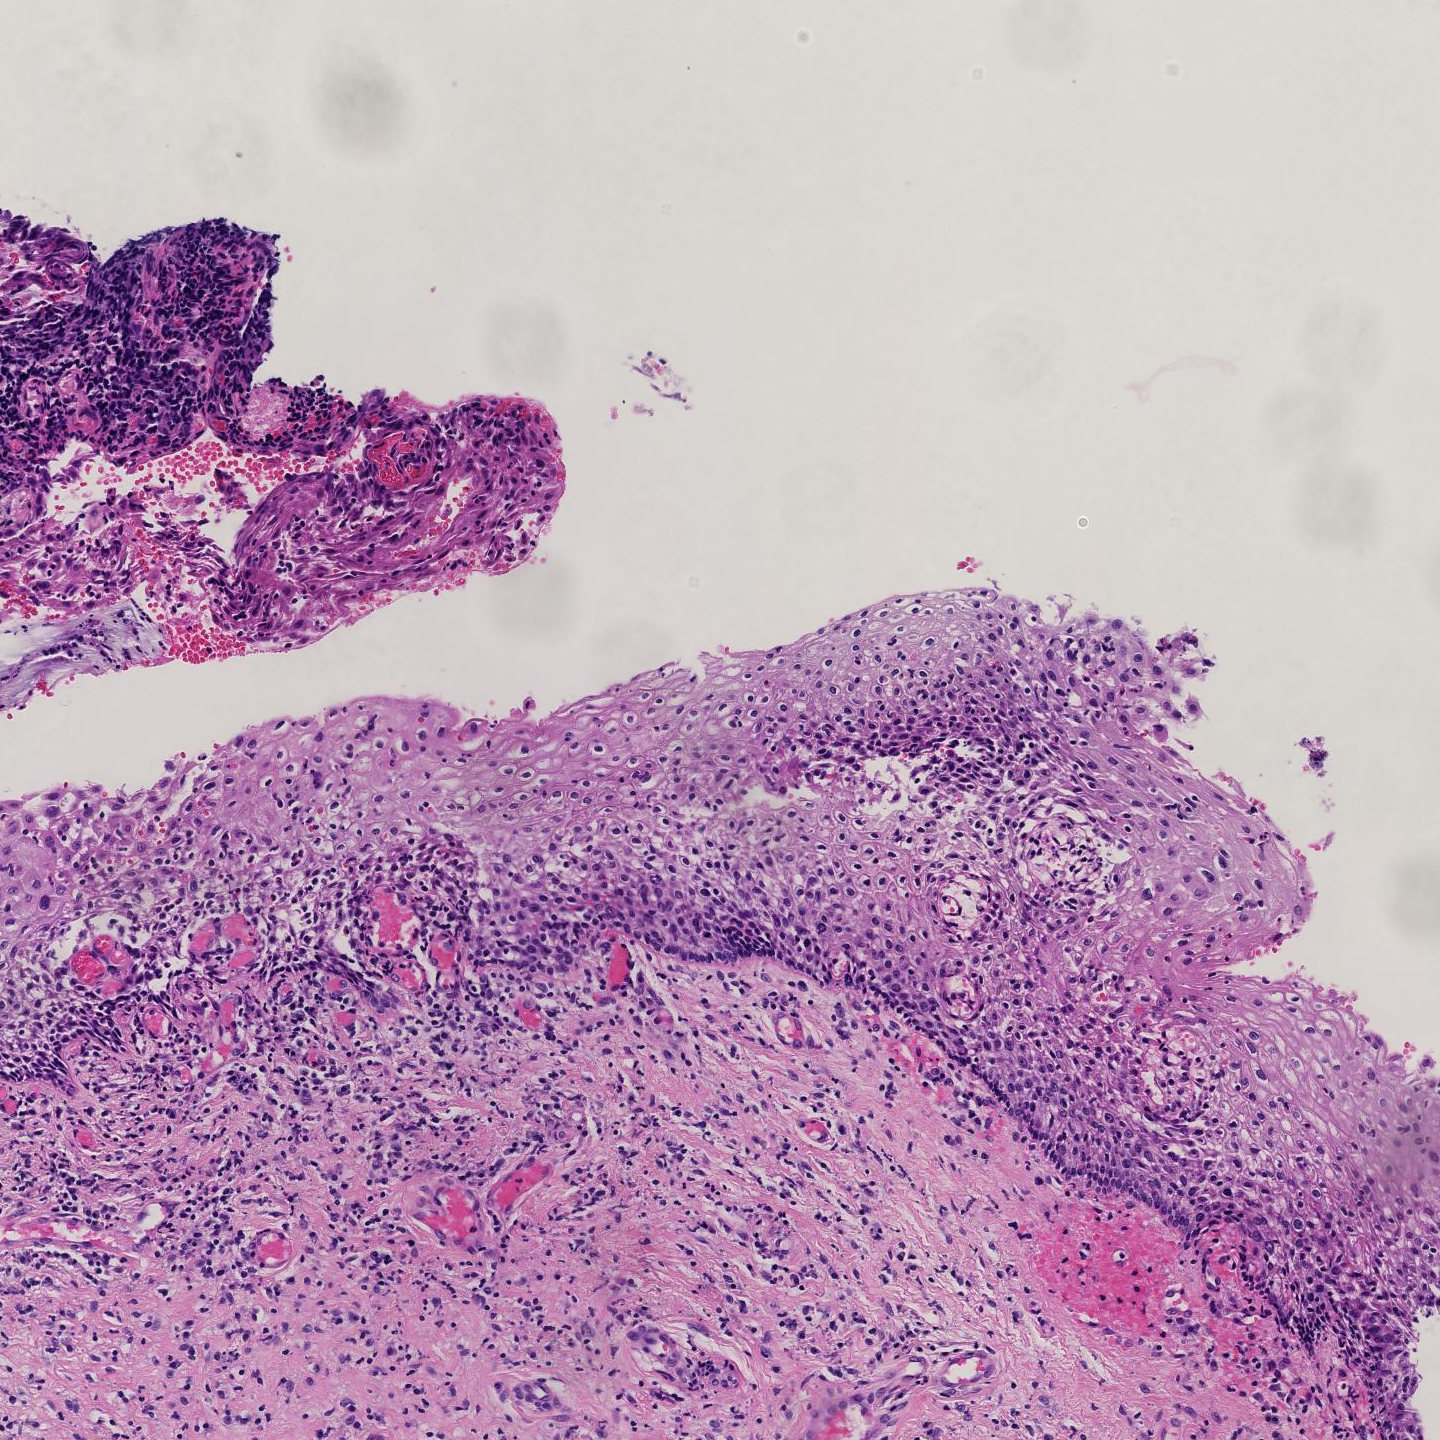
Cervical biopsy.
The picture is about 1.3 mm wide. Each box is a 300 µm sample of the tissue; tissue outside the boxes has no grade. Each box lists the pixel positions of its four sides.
LSIL (low-grade squamous intraepithelial lesion): left=170, top=703, right=501, bottom=1034; left=1045, top=725, right=1376, bottom=1056